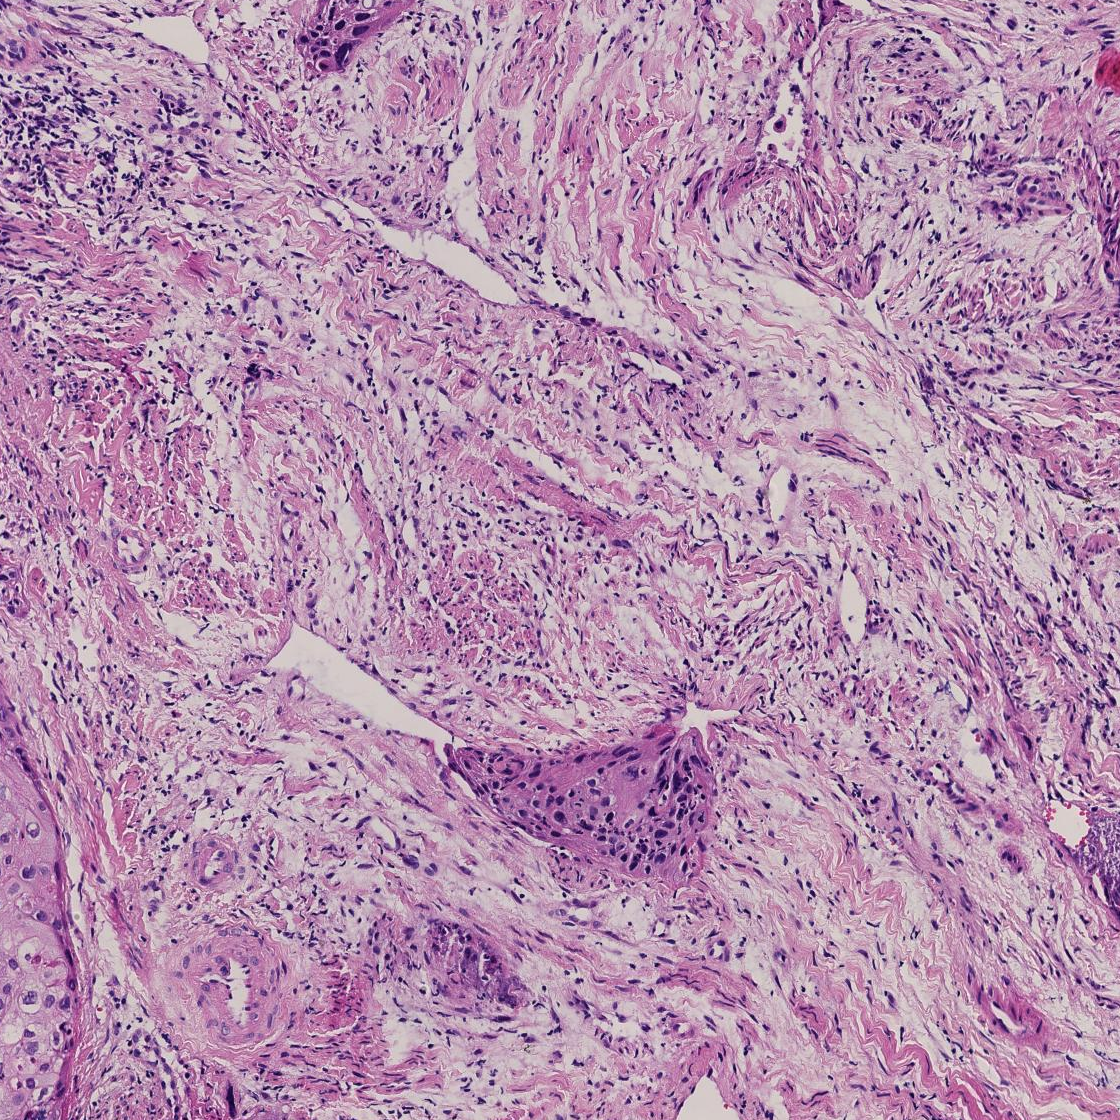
Cervical biopsy.
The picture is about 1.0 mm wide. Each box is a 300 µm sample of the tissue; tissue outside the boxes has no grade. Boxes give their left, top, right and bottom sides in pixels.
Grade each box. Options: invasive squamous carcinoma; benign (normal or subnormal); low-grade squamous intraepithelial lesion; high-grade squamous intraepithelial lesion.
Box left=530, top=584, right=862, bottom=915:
Invasive squamous carcinoma.